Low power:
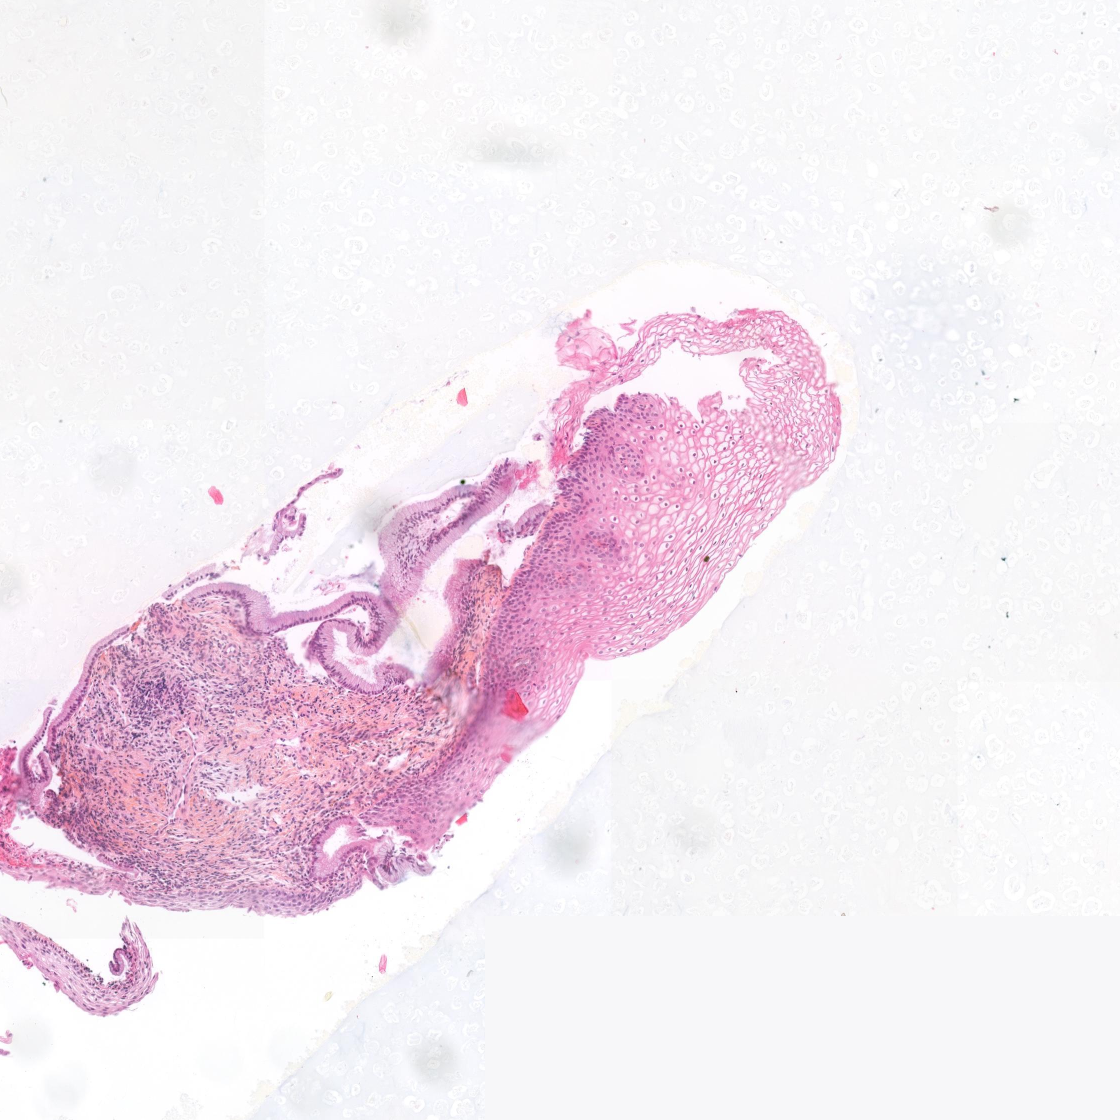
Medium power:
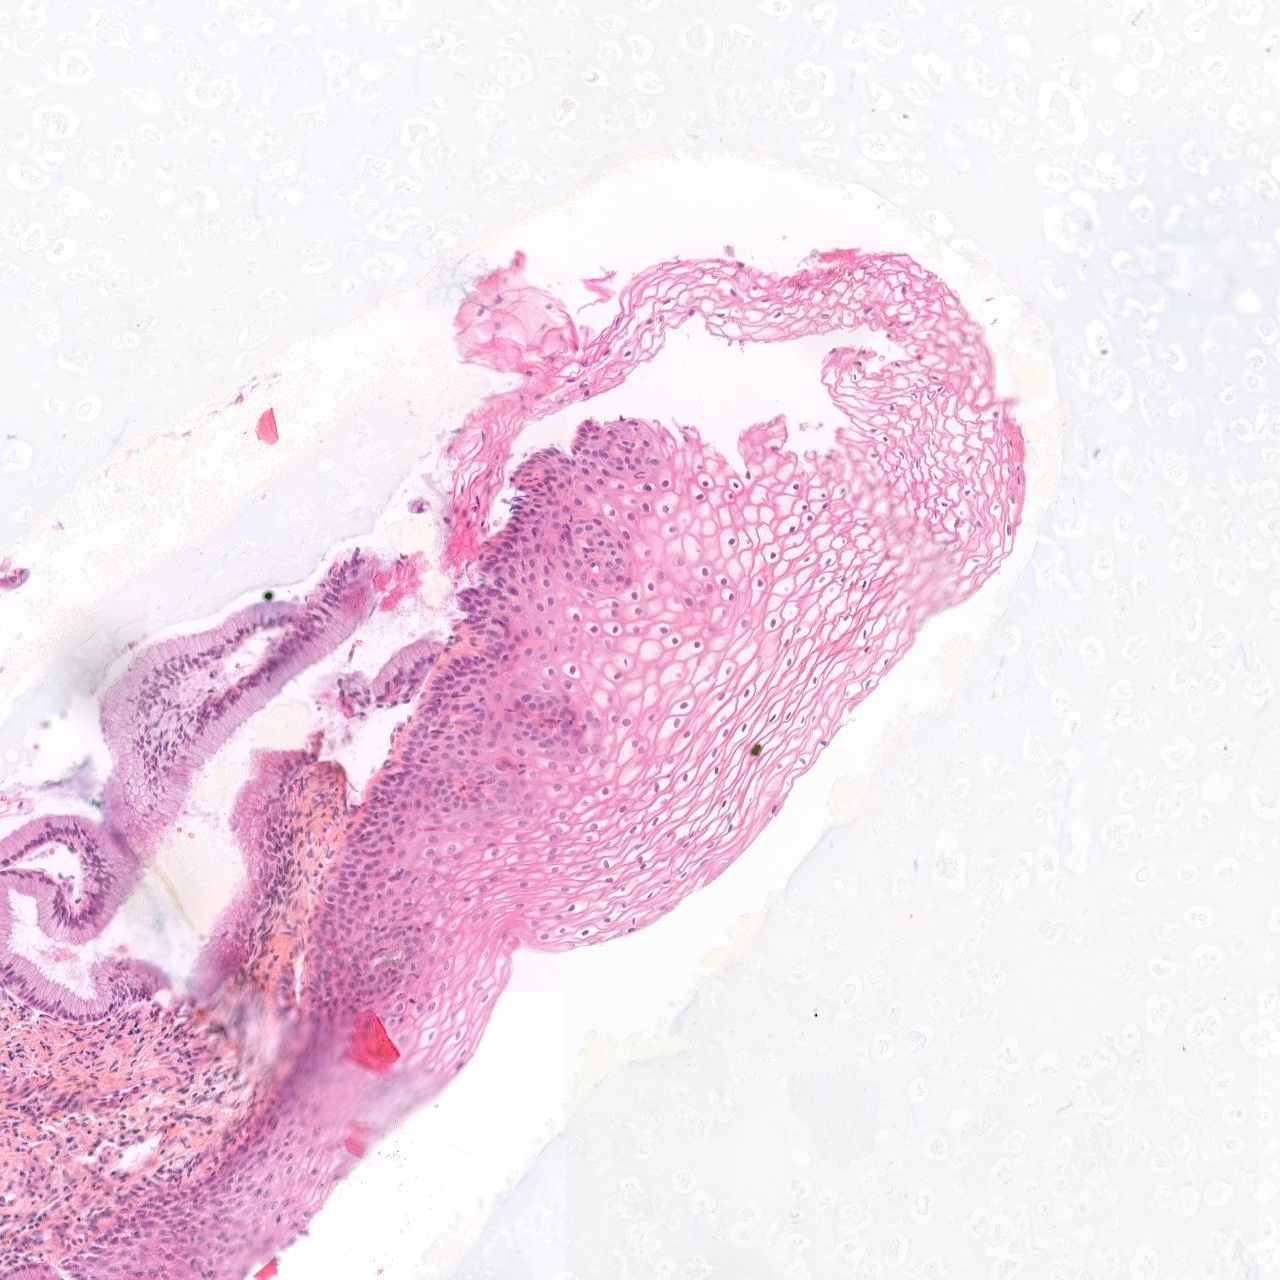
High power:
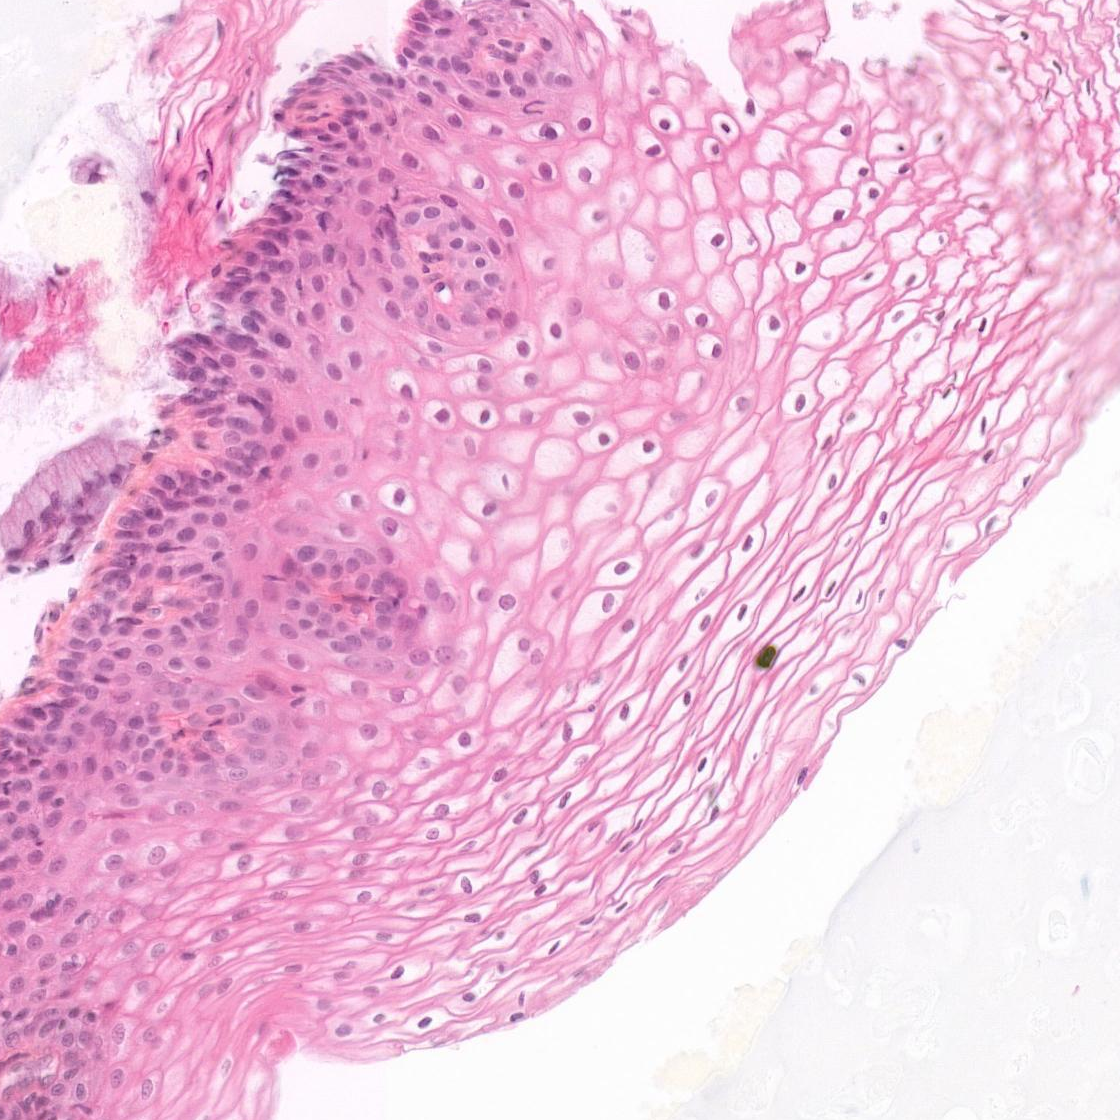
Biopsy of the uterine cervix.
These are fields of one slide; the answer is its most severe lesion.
Most severe finding on the slide: benign.